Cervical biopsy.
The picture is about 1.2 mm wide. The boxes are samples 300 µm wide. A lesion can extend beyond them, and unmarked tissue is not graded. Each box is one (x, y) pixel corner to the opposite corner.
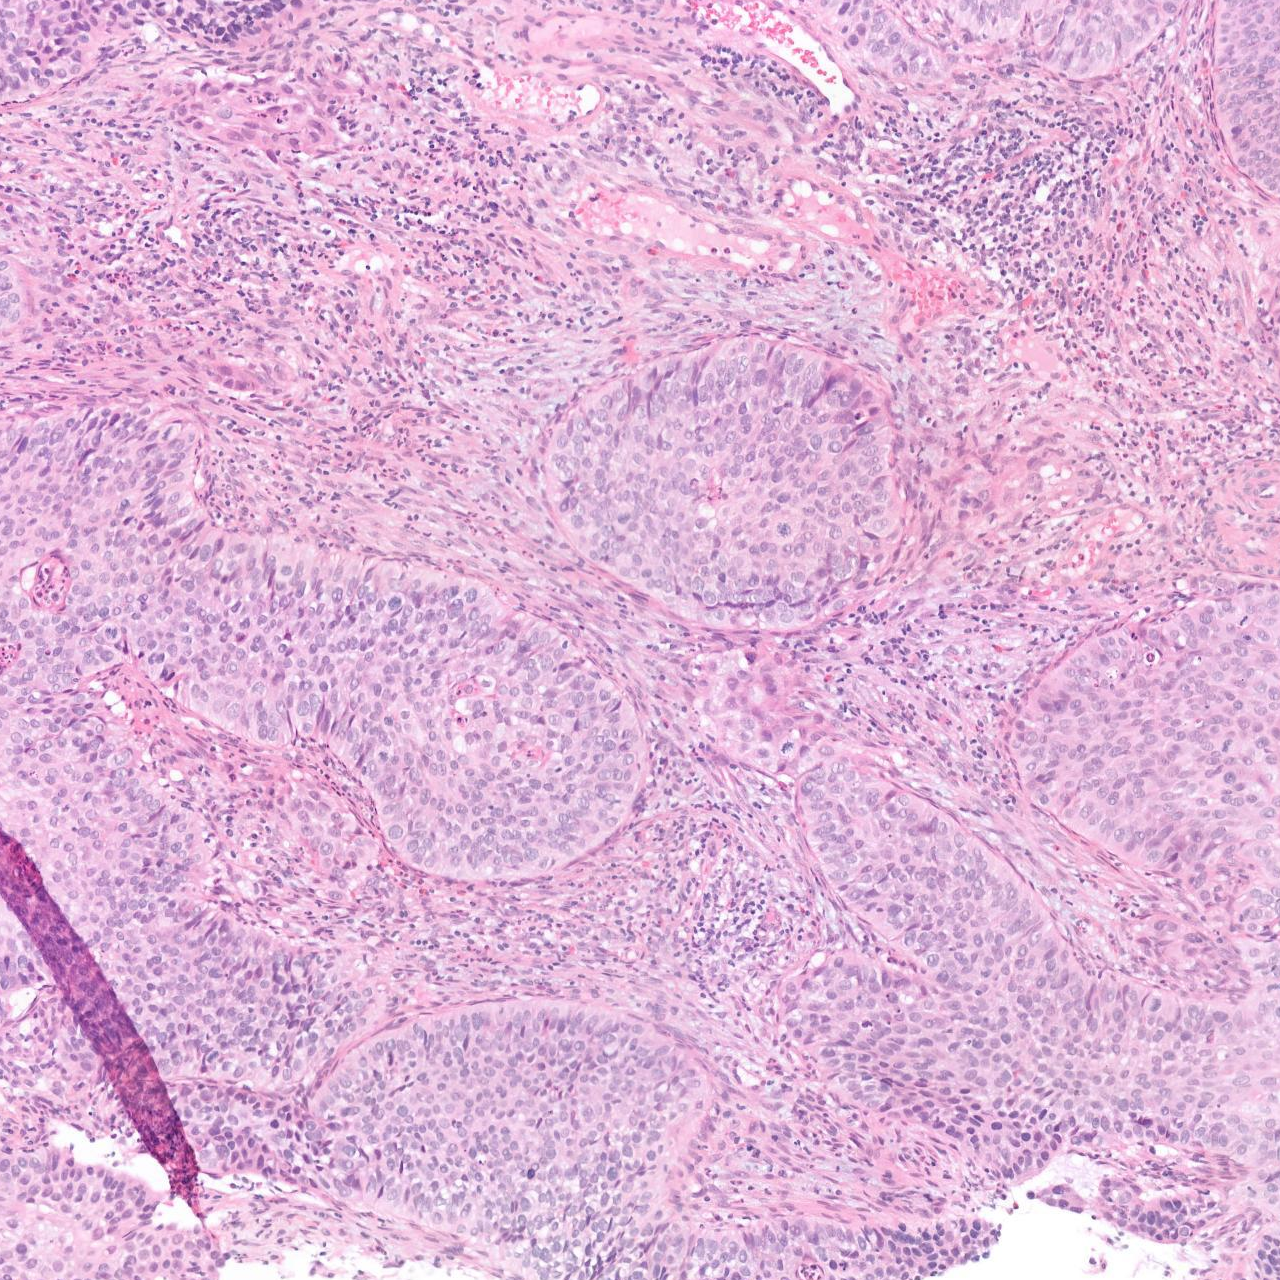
Invasive squamous carcinoma: (712, 622) to (1021, 931)